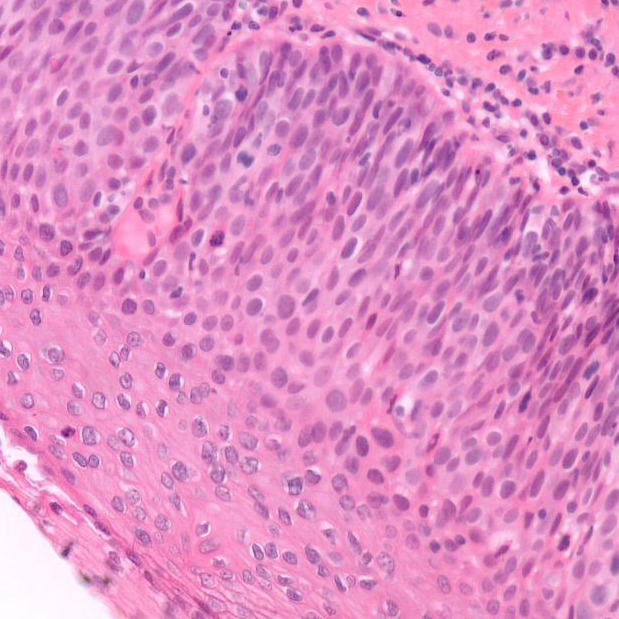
Biopsy of the uterine cervix.
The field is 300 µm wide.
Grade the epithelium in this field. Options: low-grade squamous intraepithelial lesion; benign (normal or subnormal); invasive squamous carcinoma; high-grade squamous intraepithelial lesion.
High-grade squamous intraepithelial lesion.